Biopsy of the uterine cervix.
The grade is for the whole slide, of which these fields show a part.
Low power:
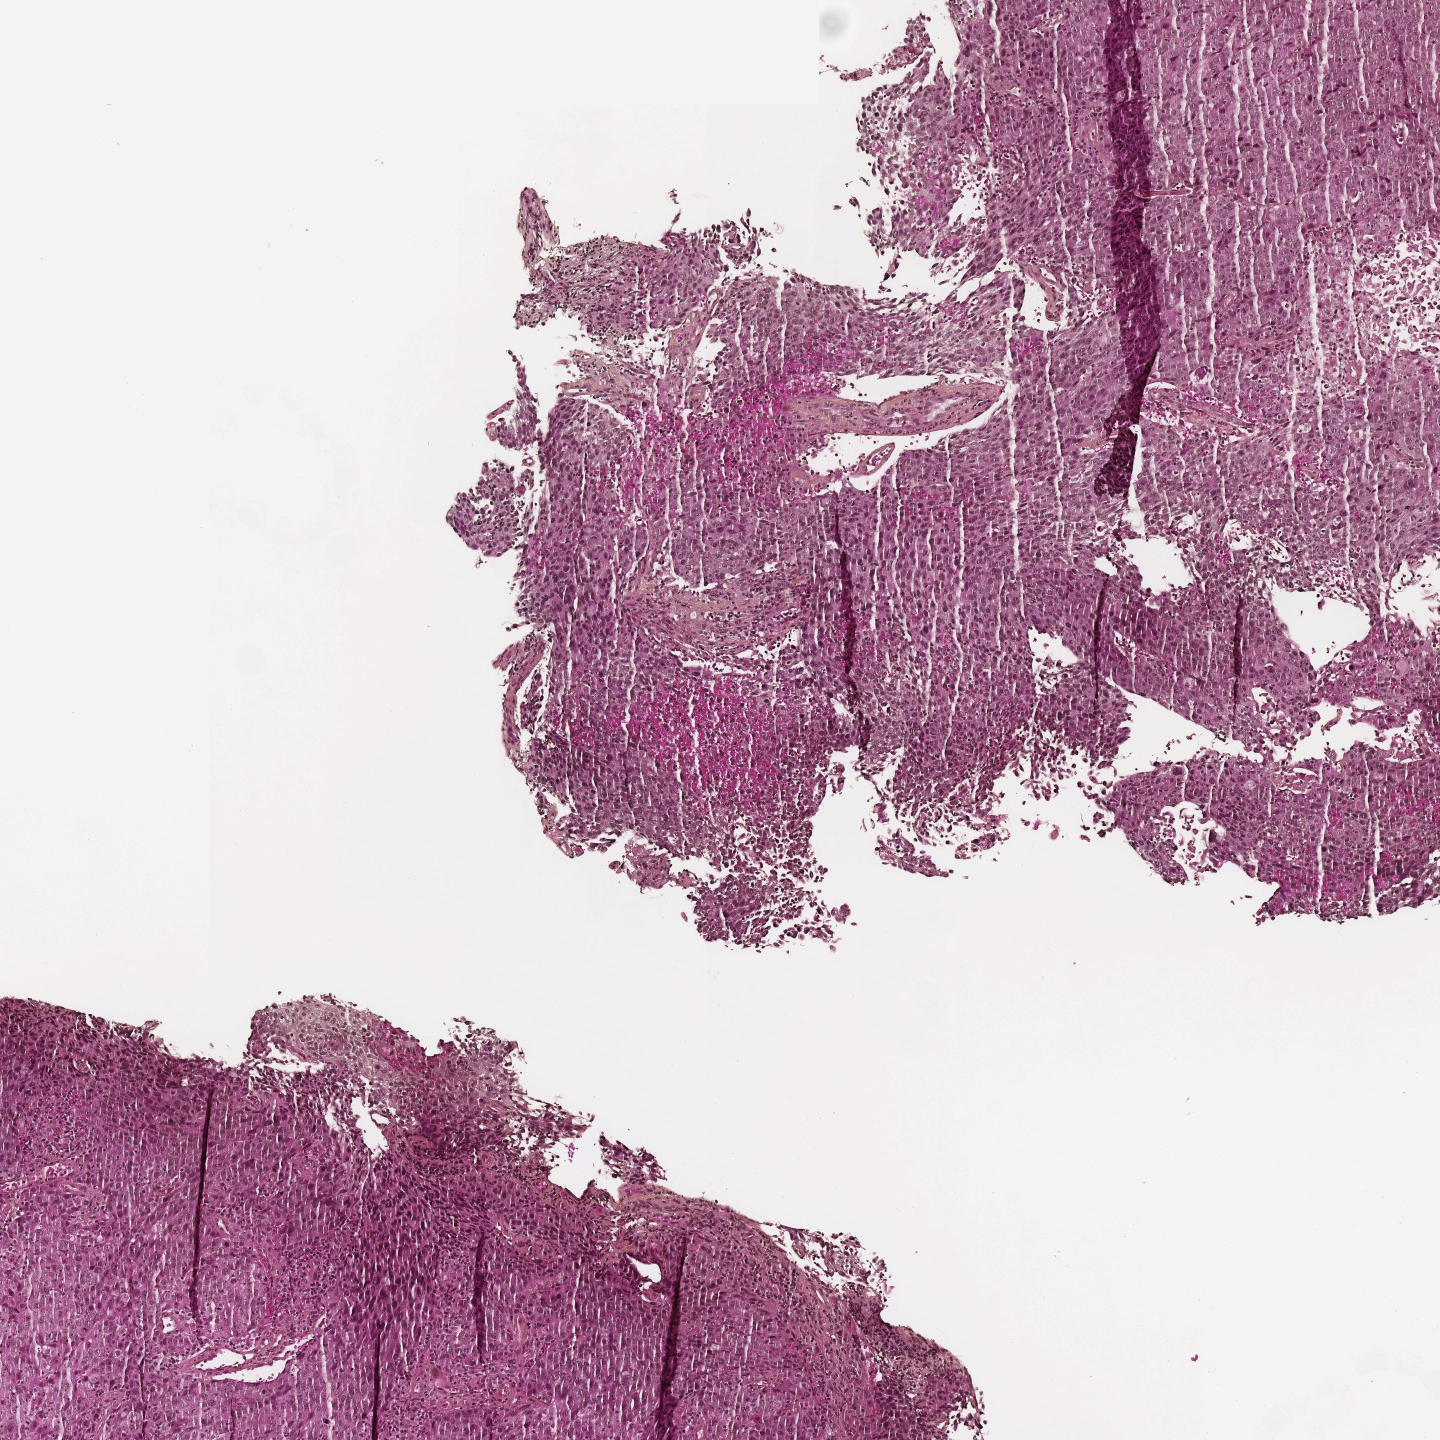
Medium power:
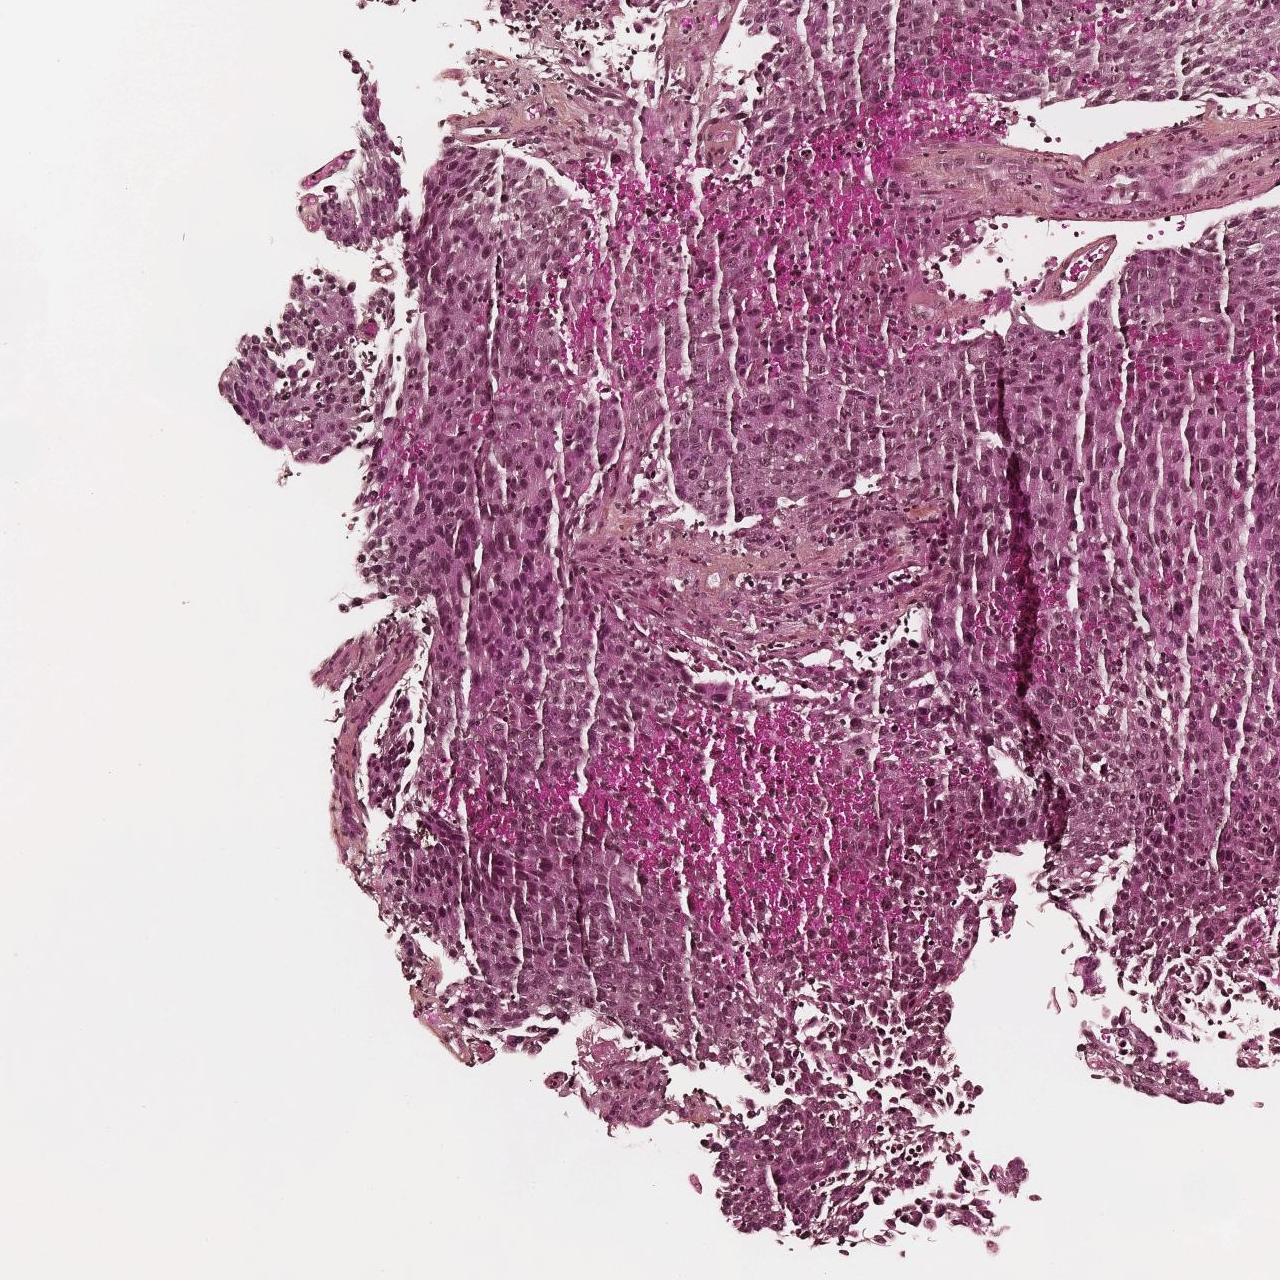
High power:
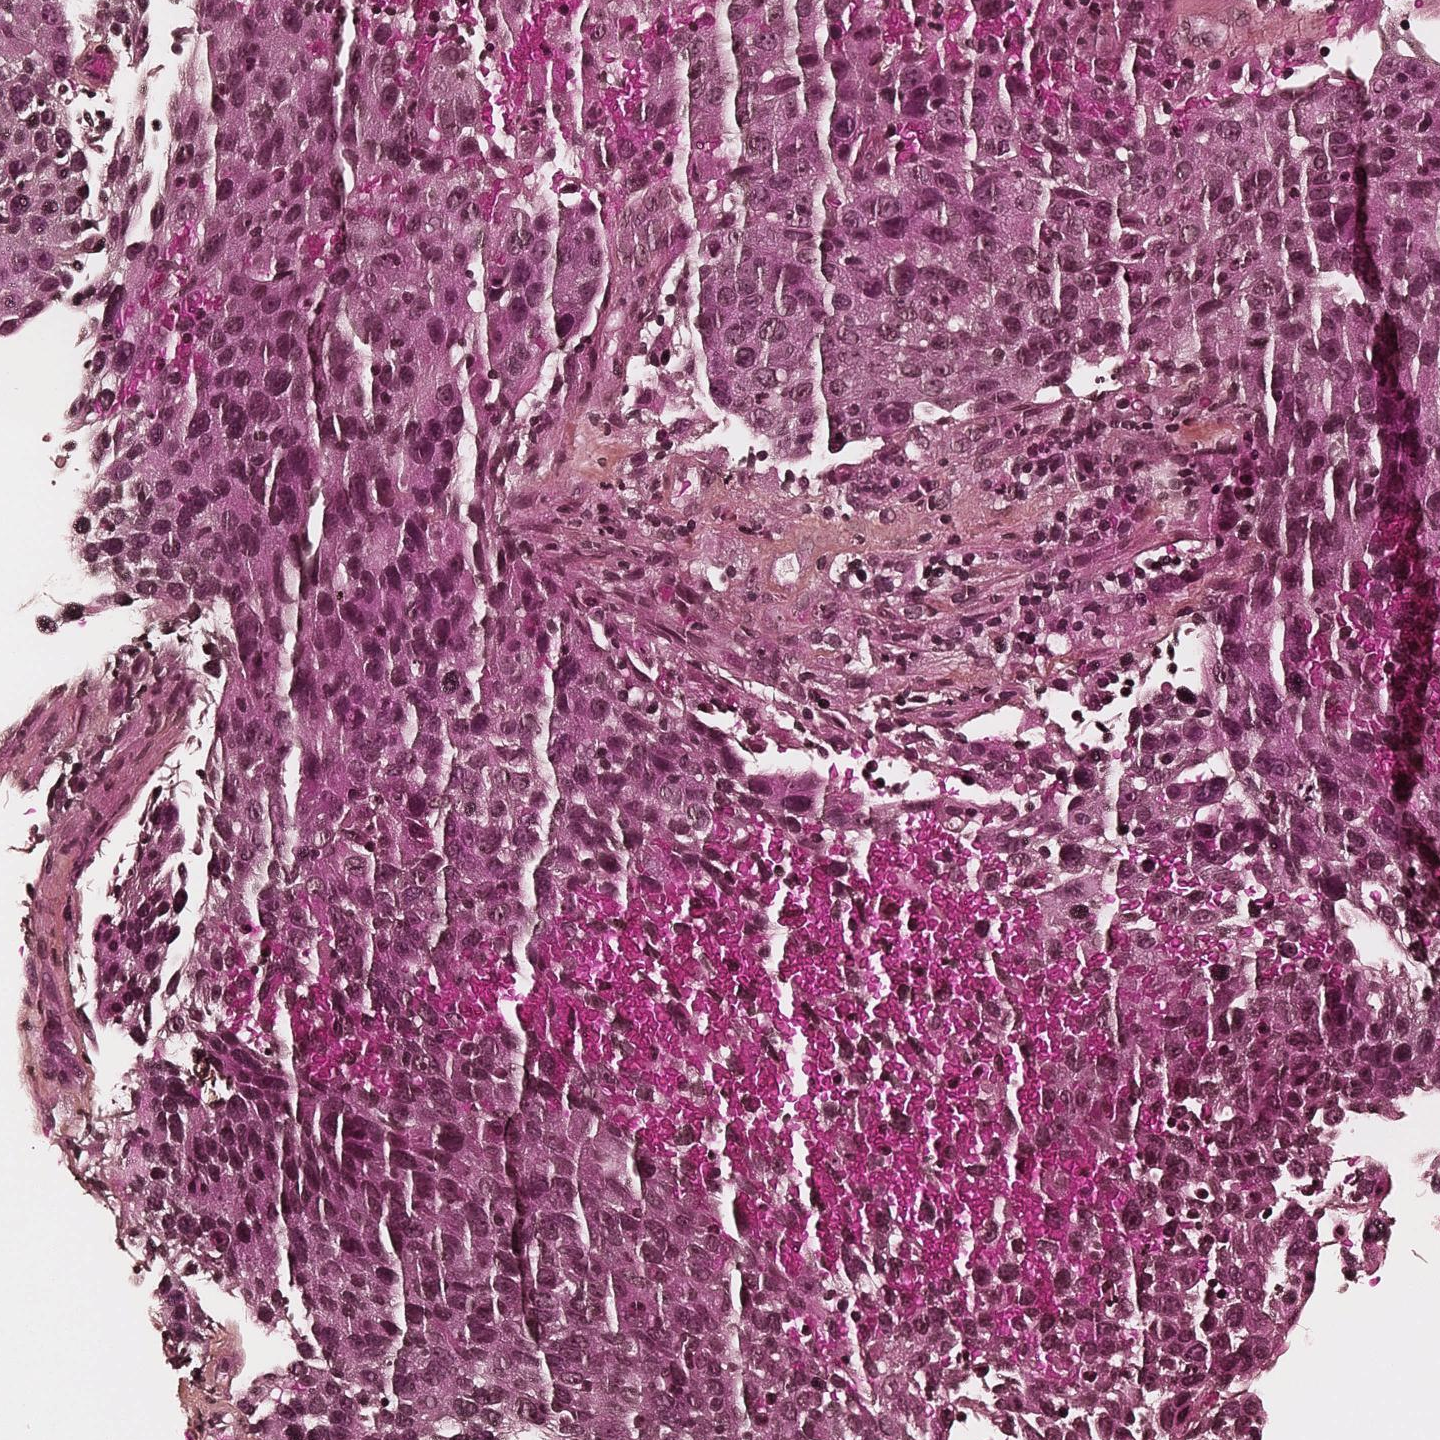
Invasive squamous carcinoma.